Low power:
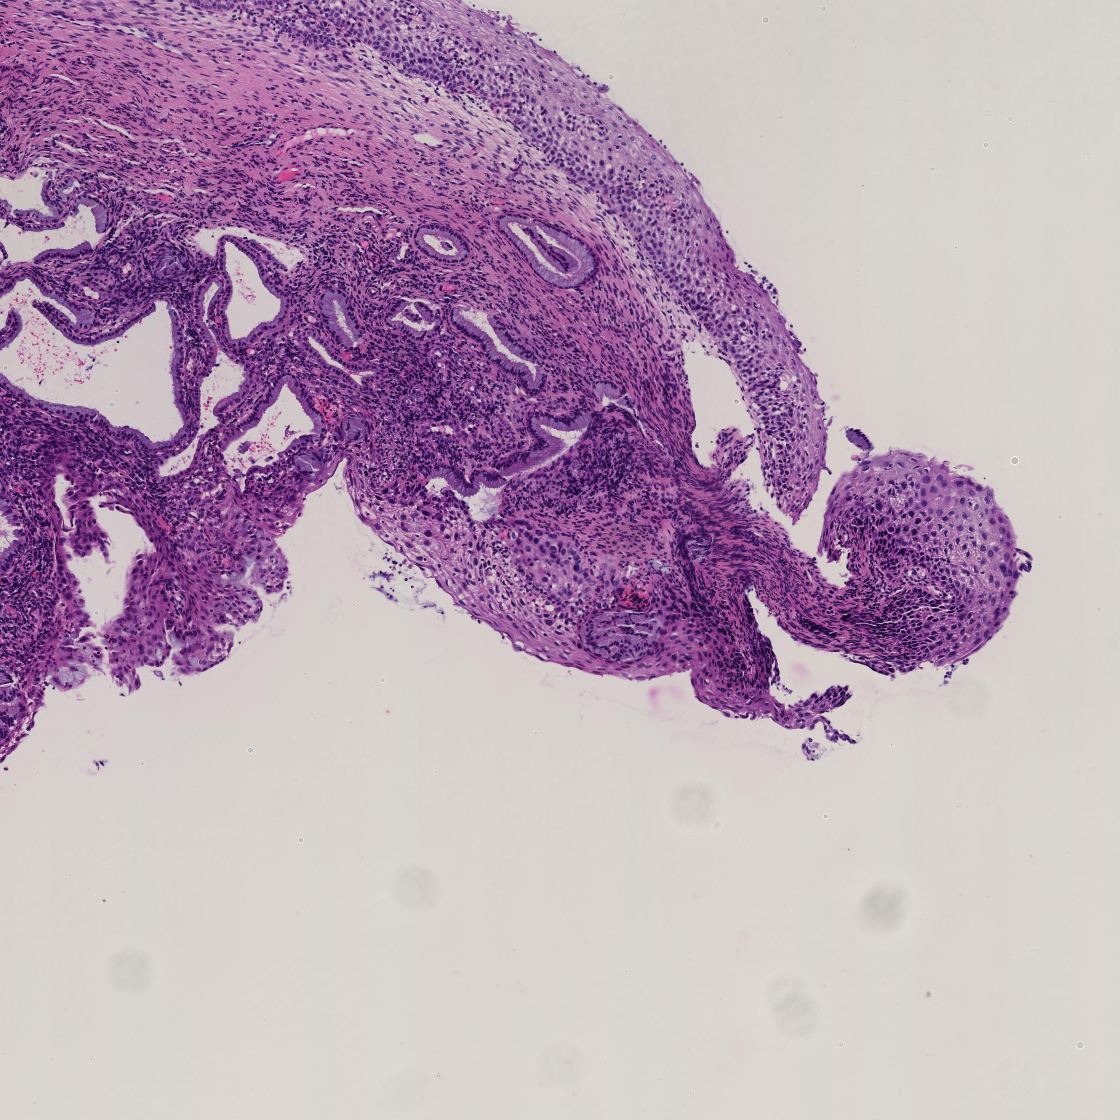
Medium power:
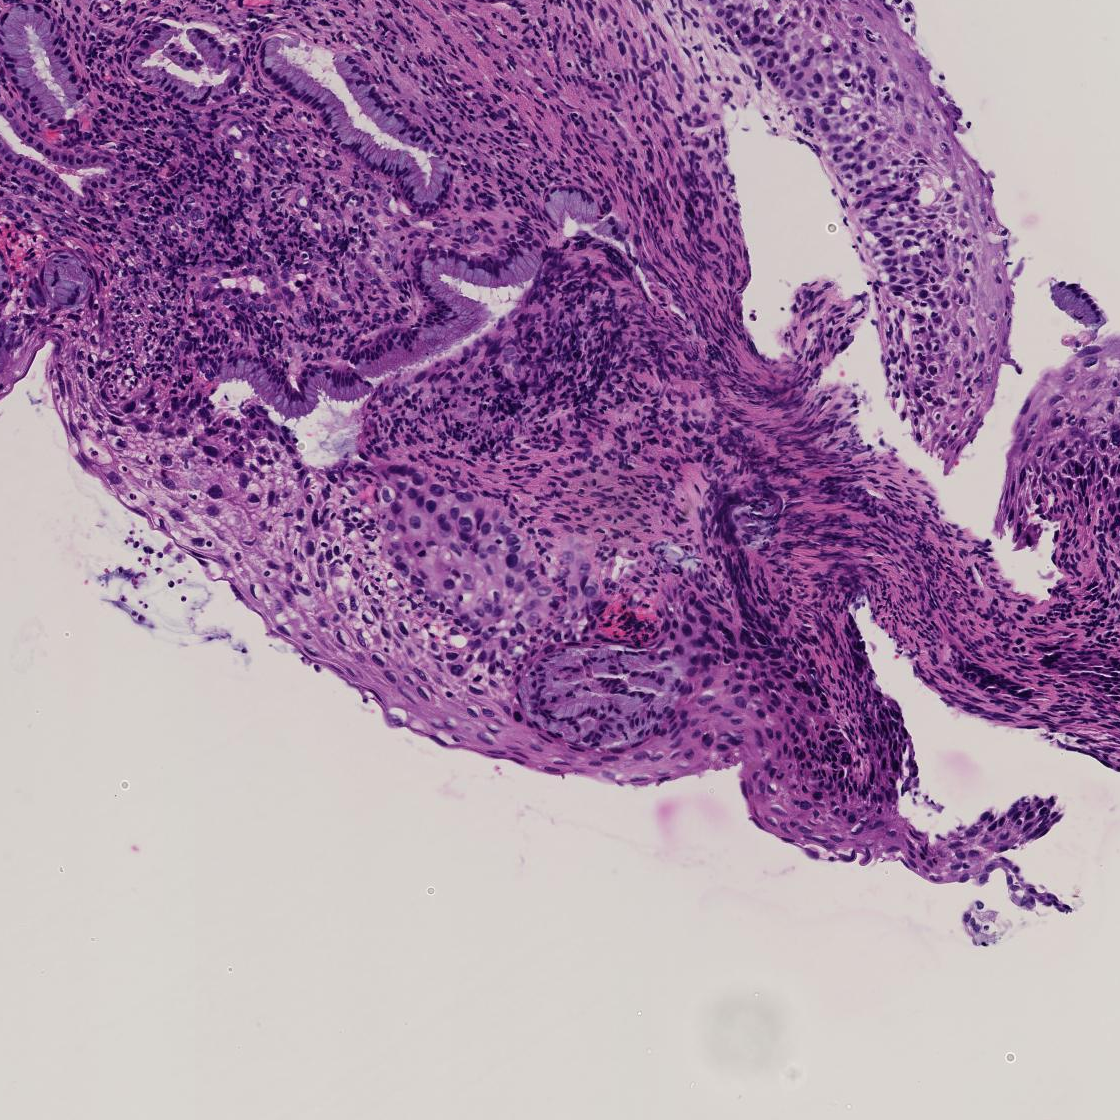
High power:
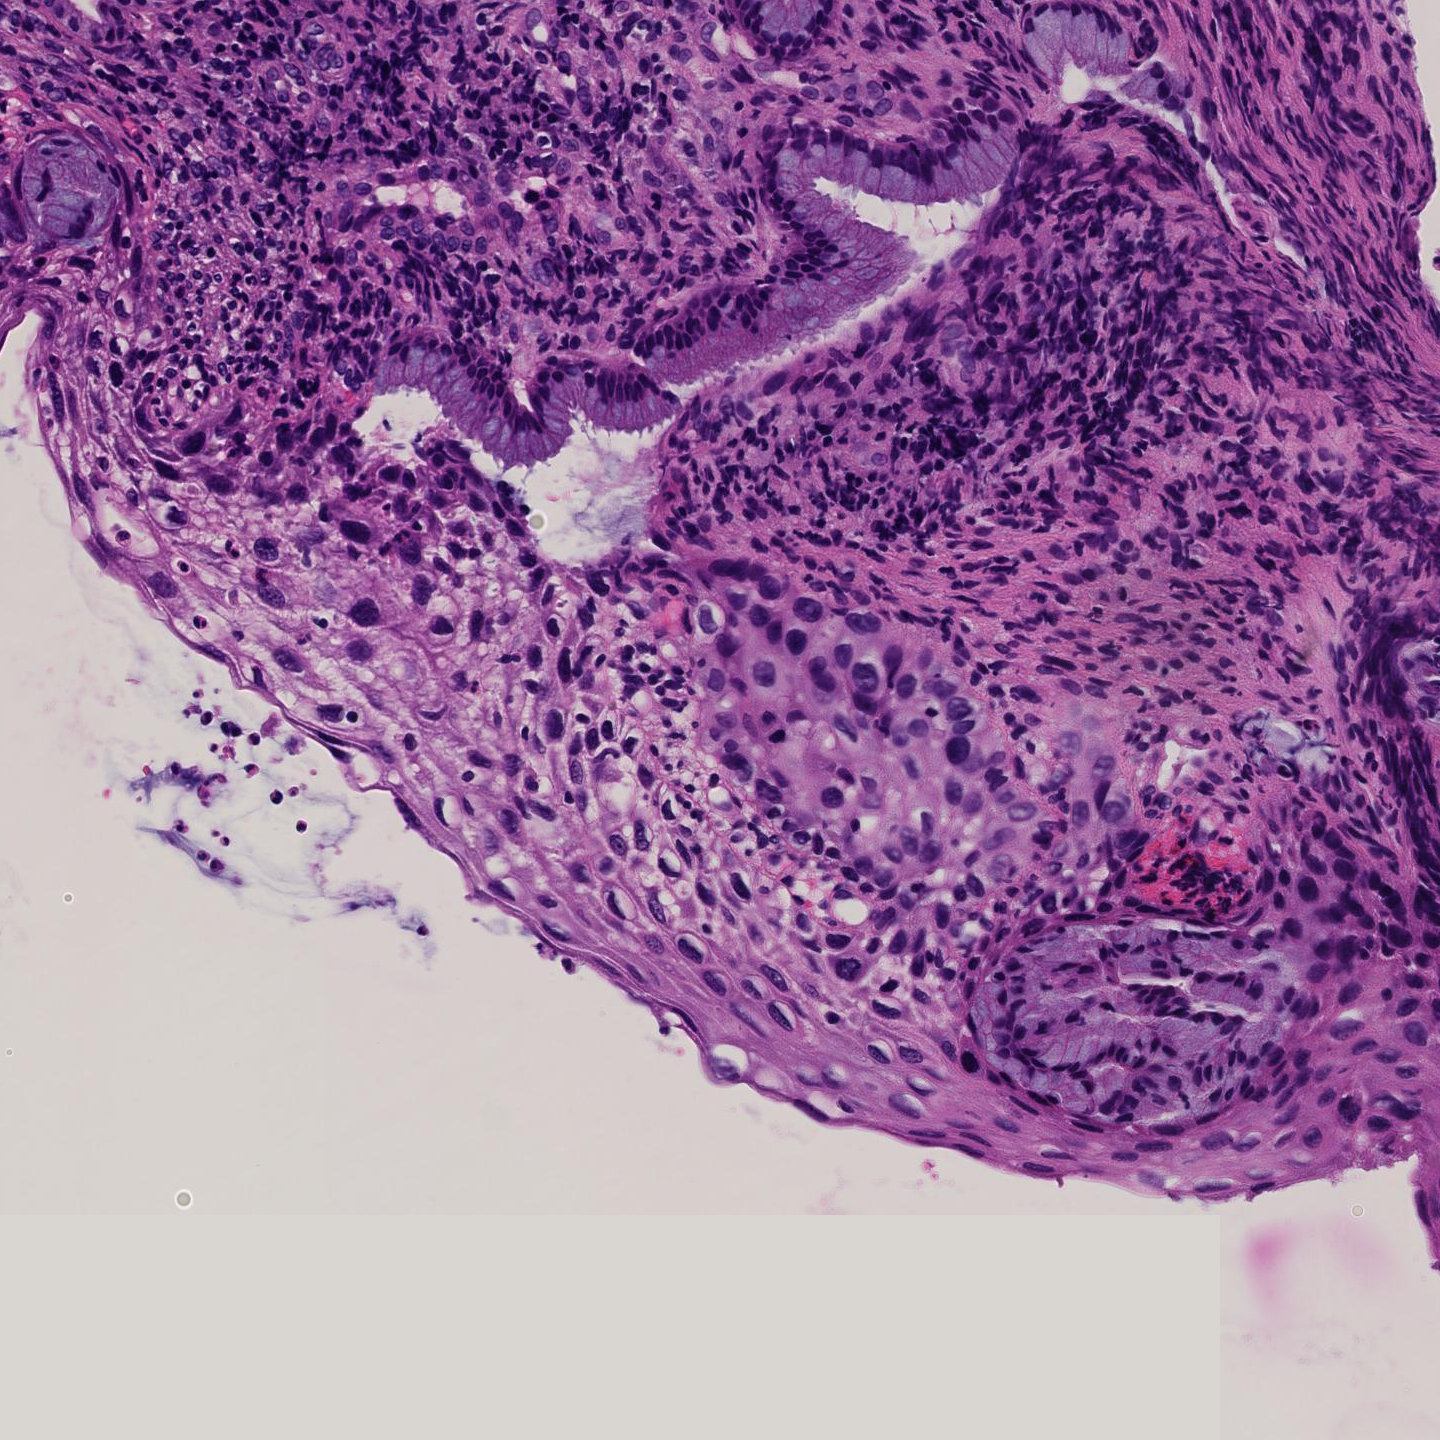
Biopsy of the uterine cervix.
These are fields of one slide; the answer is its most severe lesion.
Most severe finding on the slide: low-grade squamous intraepithelial lesion.